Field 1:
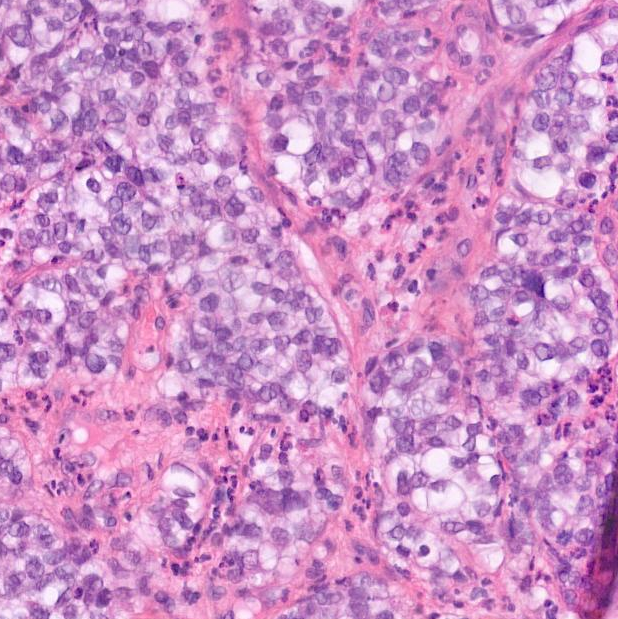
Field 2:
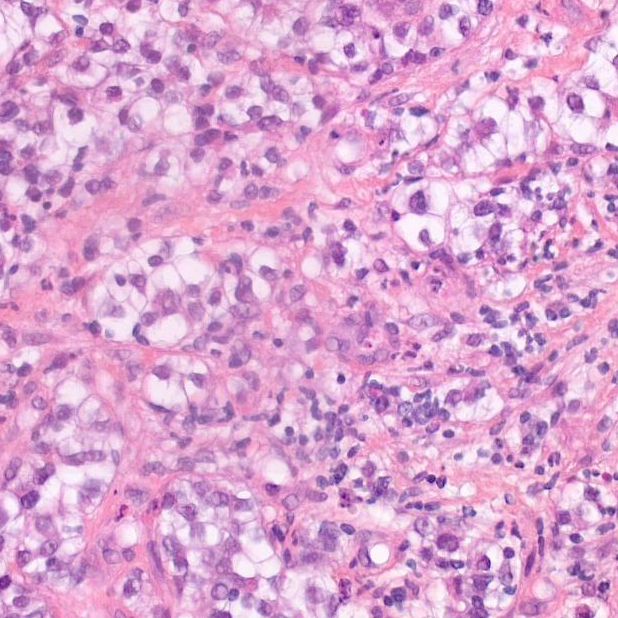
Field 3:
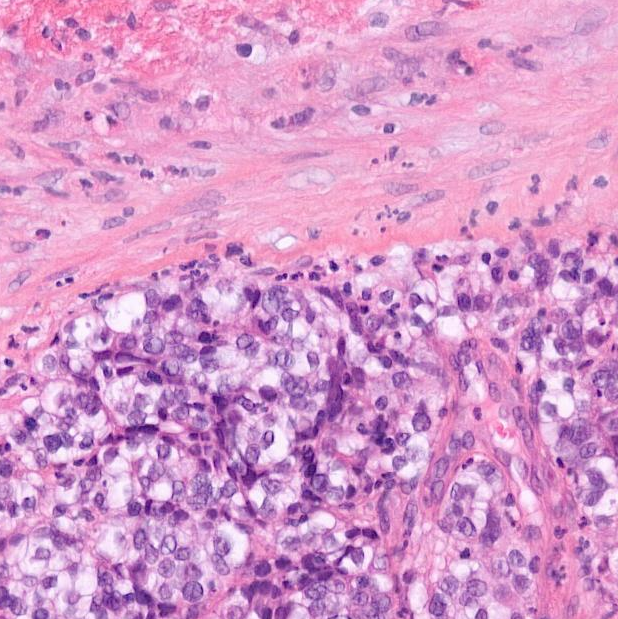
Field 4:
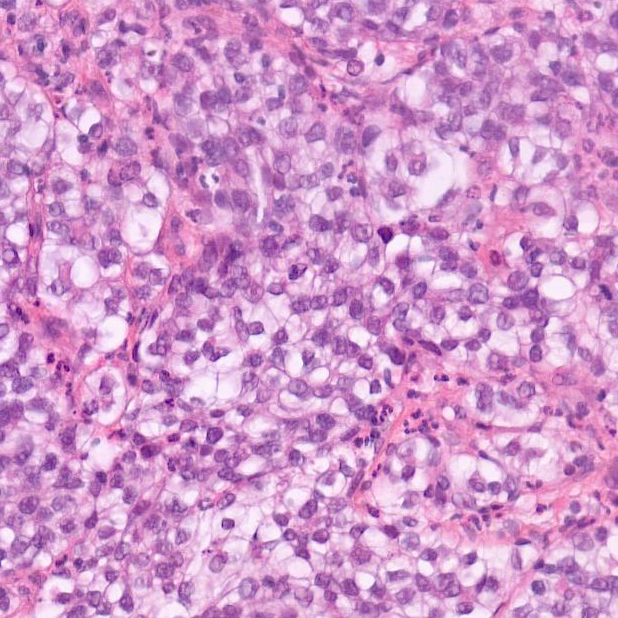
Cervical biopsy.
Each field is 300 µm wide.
Field 1: invasive squamous carcinoma.
Field 2: invasive squamous carcinoma.
Field 3: invasive squamous carcinoma.
Field 4: invasive squamous carcinoma.